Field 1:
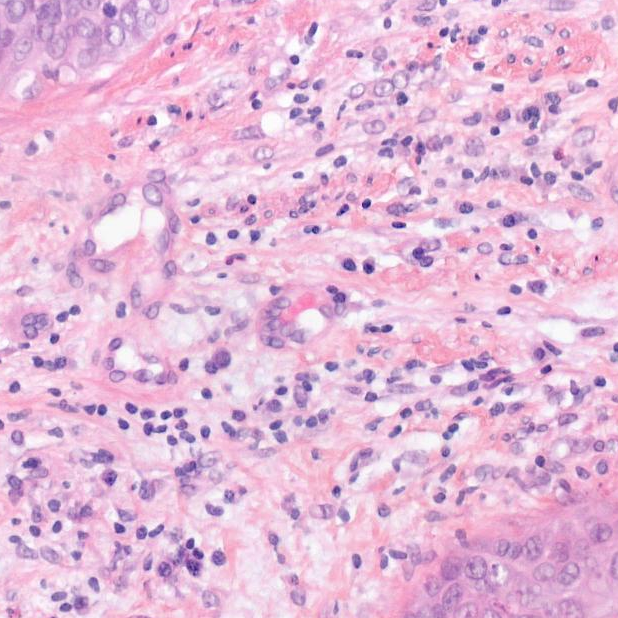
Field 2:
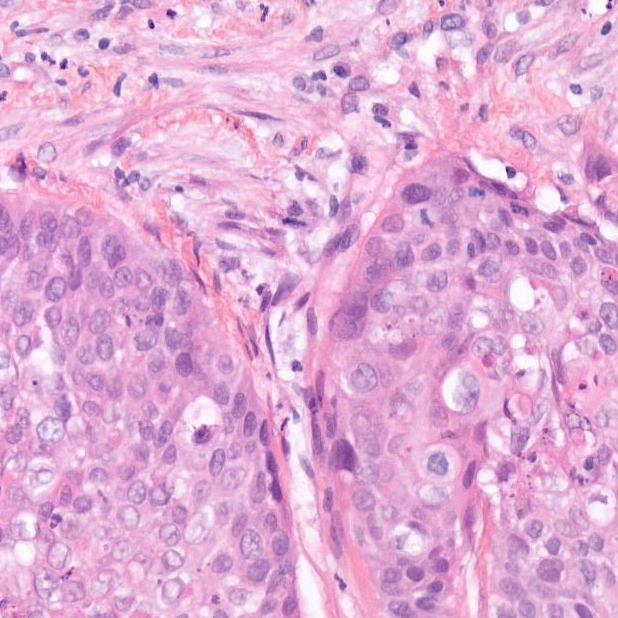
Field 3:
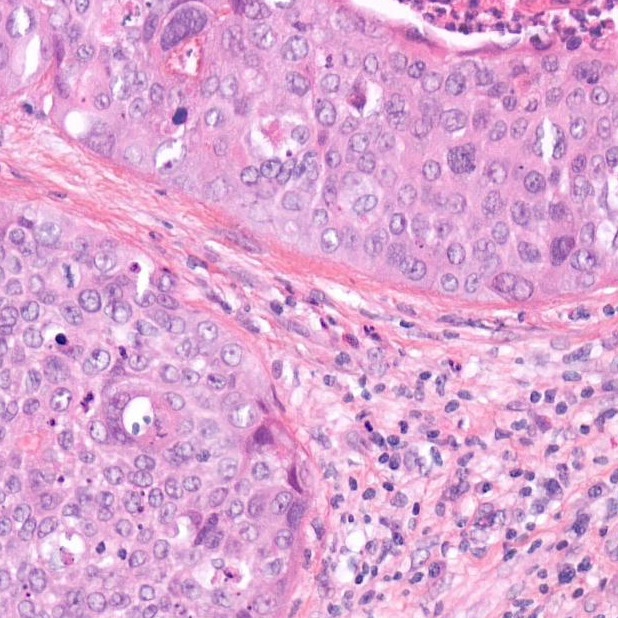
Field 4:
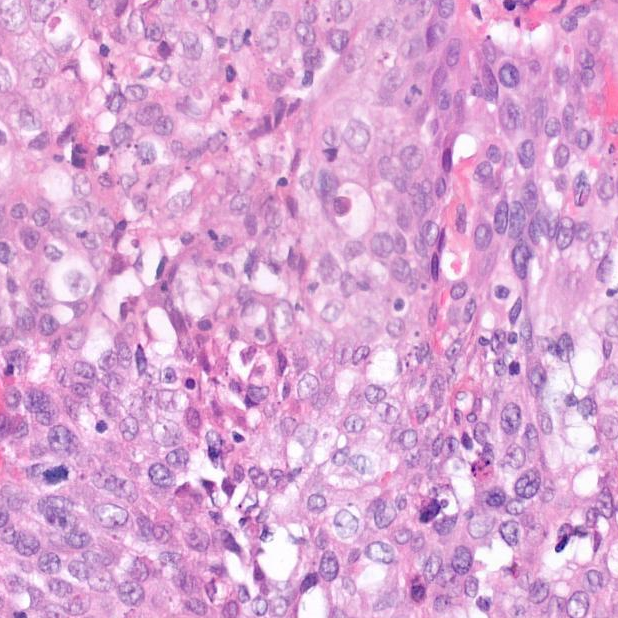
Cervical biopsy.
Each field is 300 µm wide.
Field 1: invasive squamous carcinoma.
Field 2: invasive squamous carcinoma.
Field 3: invasive squamous carcinoma.
Field 4: invasive squamous carcinoma.